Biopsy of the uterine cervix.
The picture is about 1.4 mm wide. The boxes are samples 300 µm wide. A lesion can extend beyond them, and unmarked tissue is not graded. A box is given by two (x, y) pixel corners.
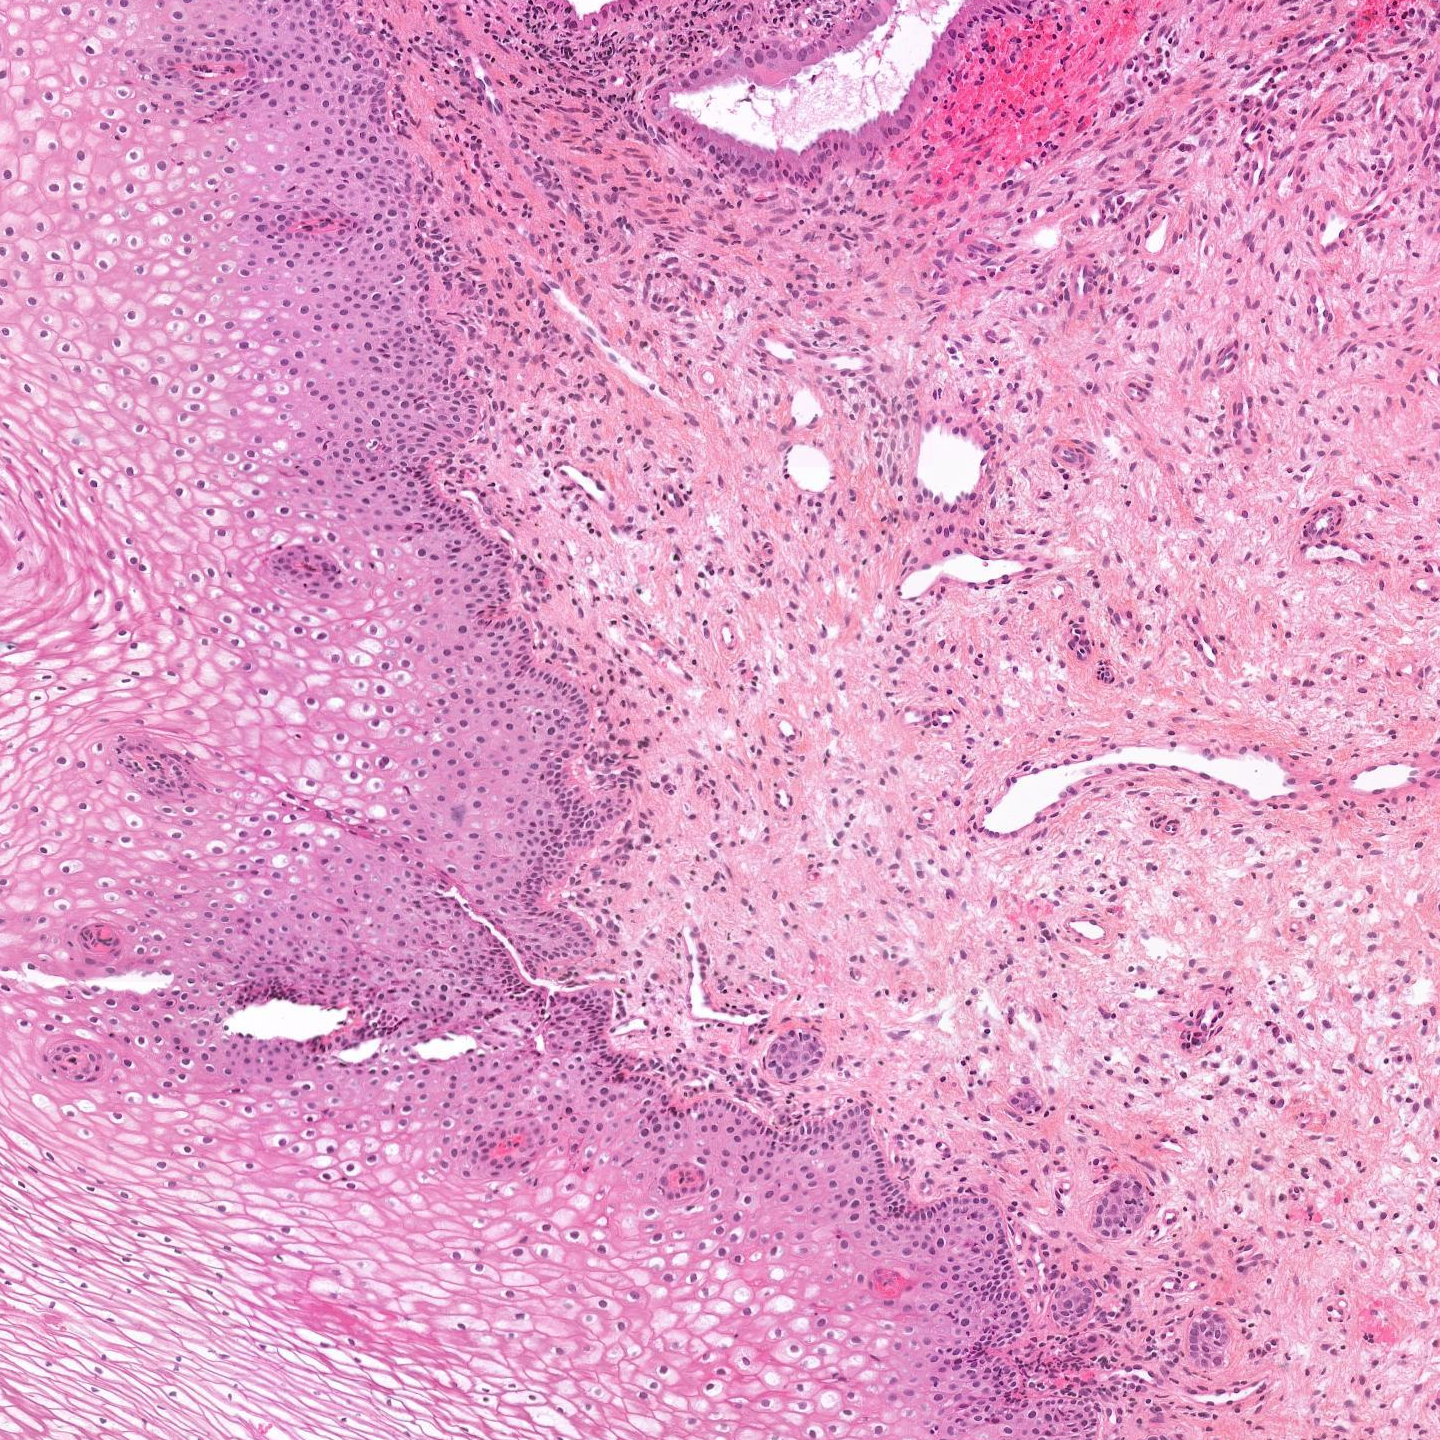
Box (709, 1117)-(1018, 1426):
Benign (normal or subnormal).
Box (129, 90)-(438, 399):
Benign (normal or subnormal).
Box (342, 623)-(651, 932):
Benign (normal or subnormal).